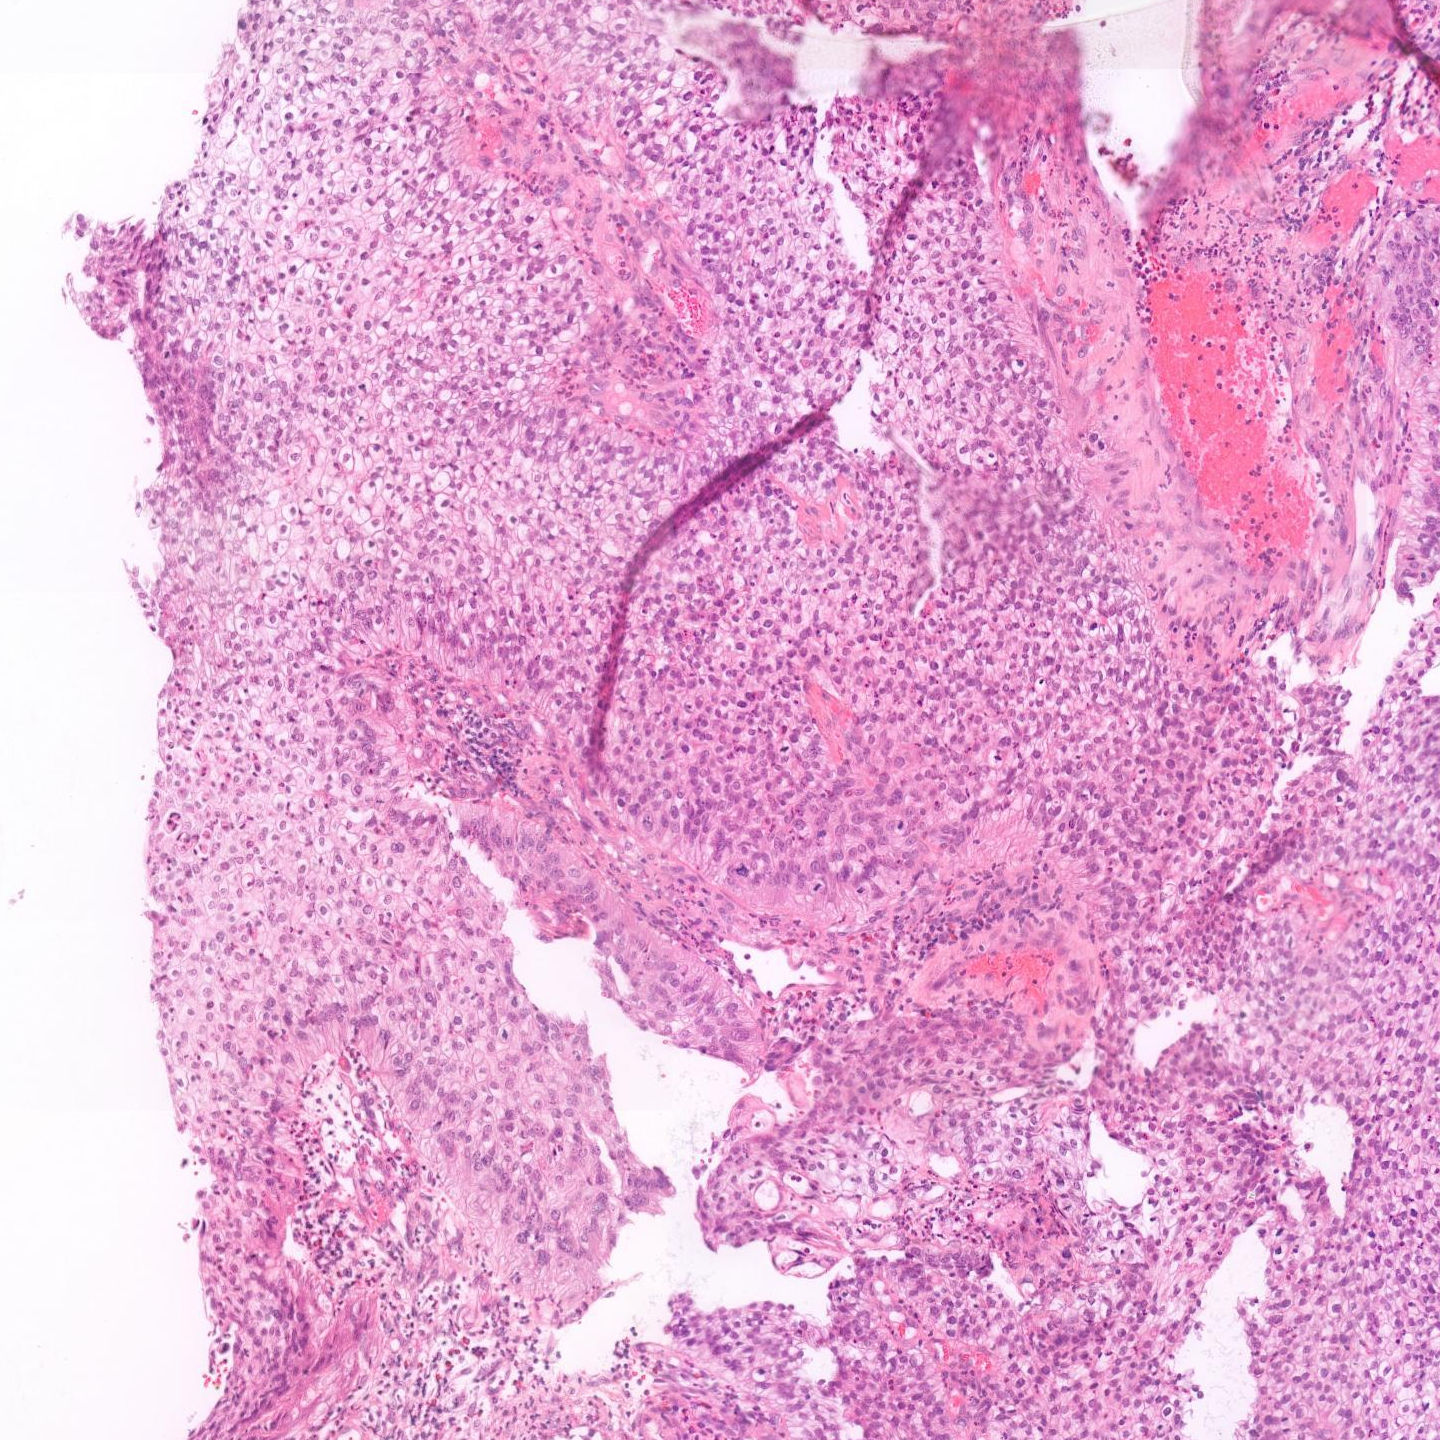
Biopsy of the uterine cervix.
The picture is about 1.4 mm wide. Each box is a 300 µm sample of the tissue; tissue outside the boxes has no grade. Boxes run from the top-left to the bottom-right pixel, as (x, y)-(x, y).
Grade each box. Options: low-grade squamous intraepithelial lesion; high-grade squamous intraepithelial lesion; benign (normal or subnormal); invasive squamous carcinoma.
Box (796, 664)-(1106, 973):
Invasive squamous carcinoma.